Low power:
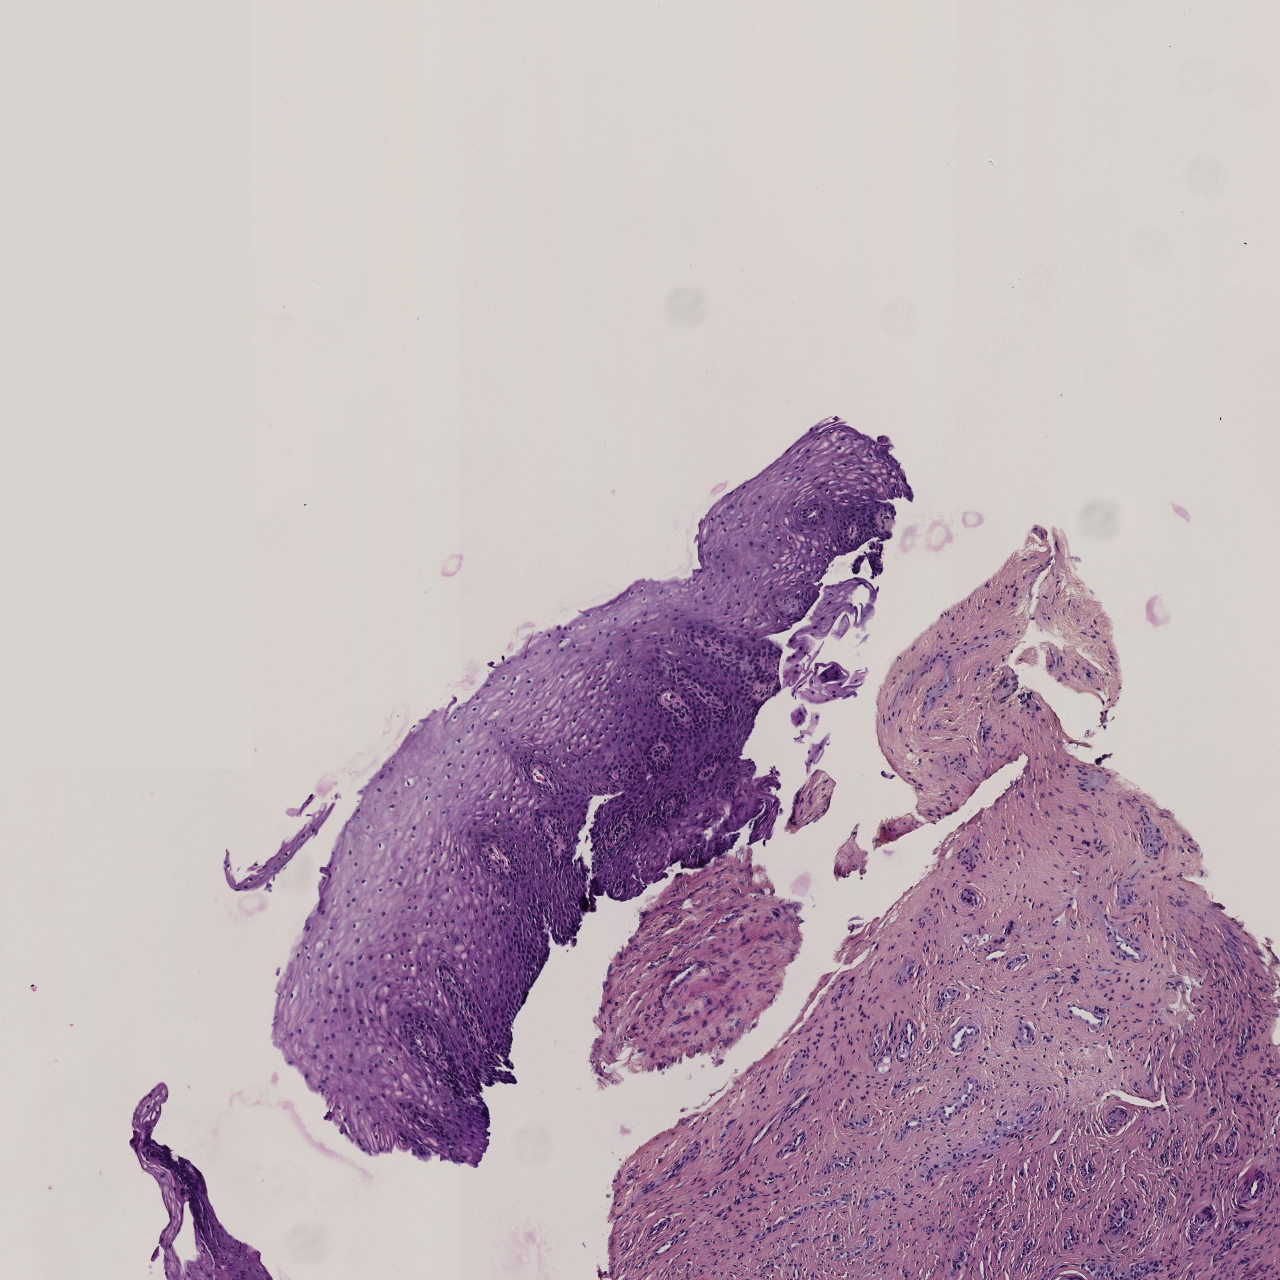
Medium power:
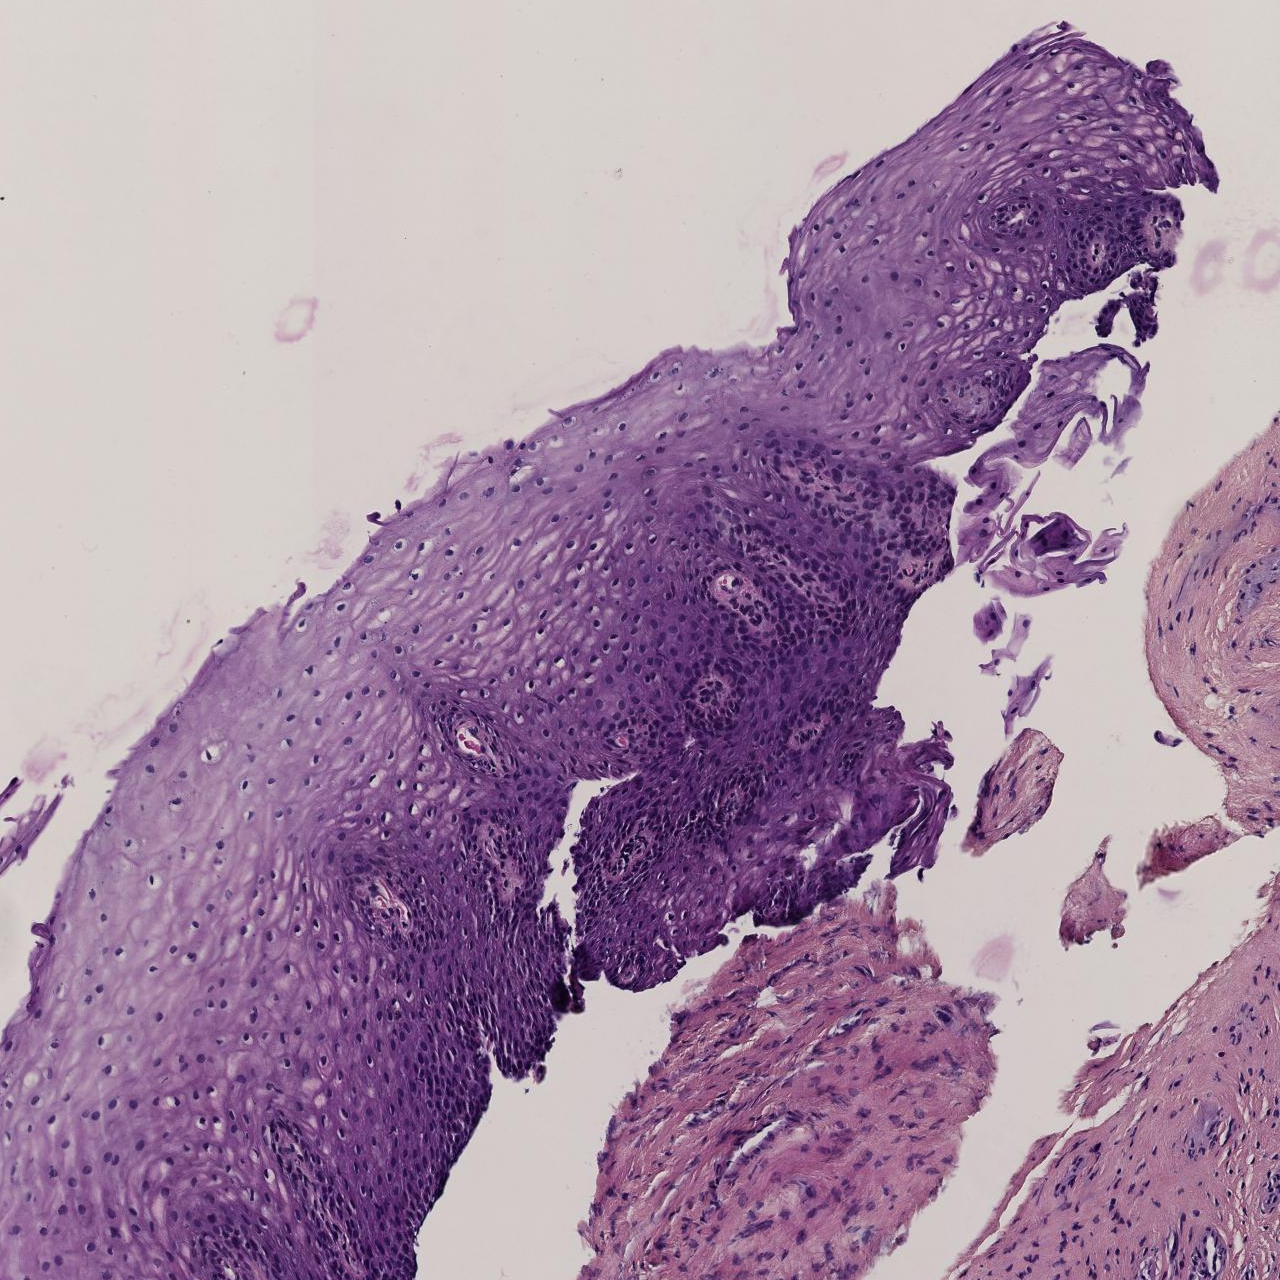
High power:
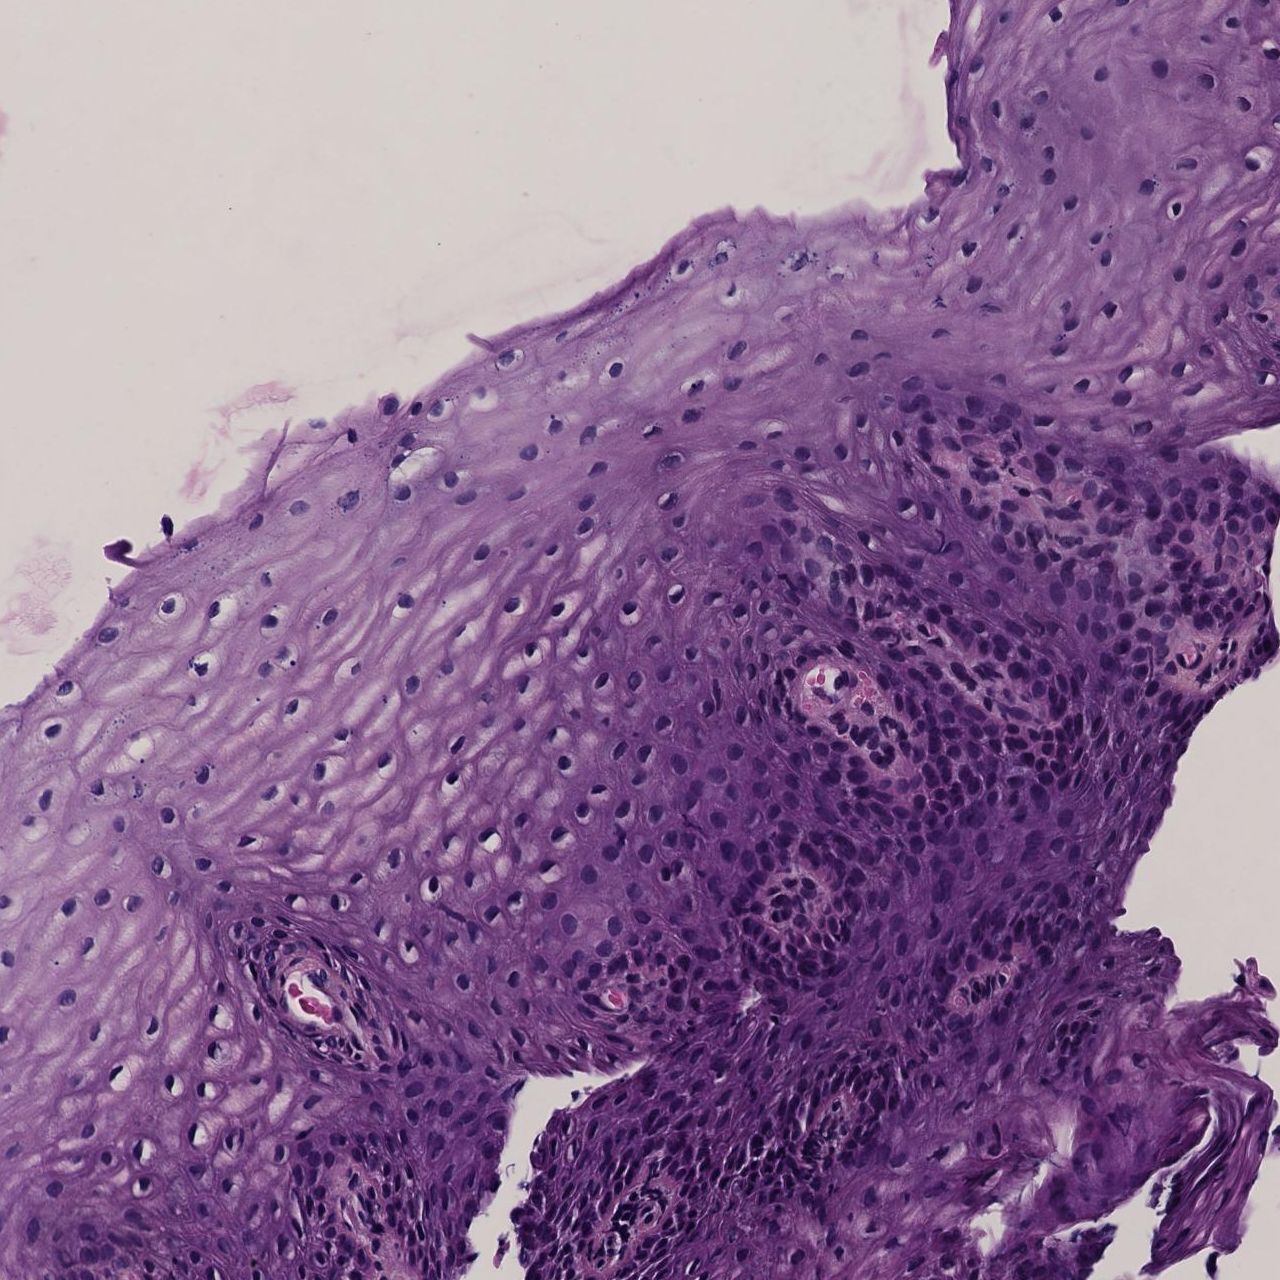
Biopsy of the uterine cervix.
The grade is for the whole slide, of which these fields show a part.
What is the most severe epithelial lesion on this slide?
Benign (normal or subnormal).